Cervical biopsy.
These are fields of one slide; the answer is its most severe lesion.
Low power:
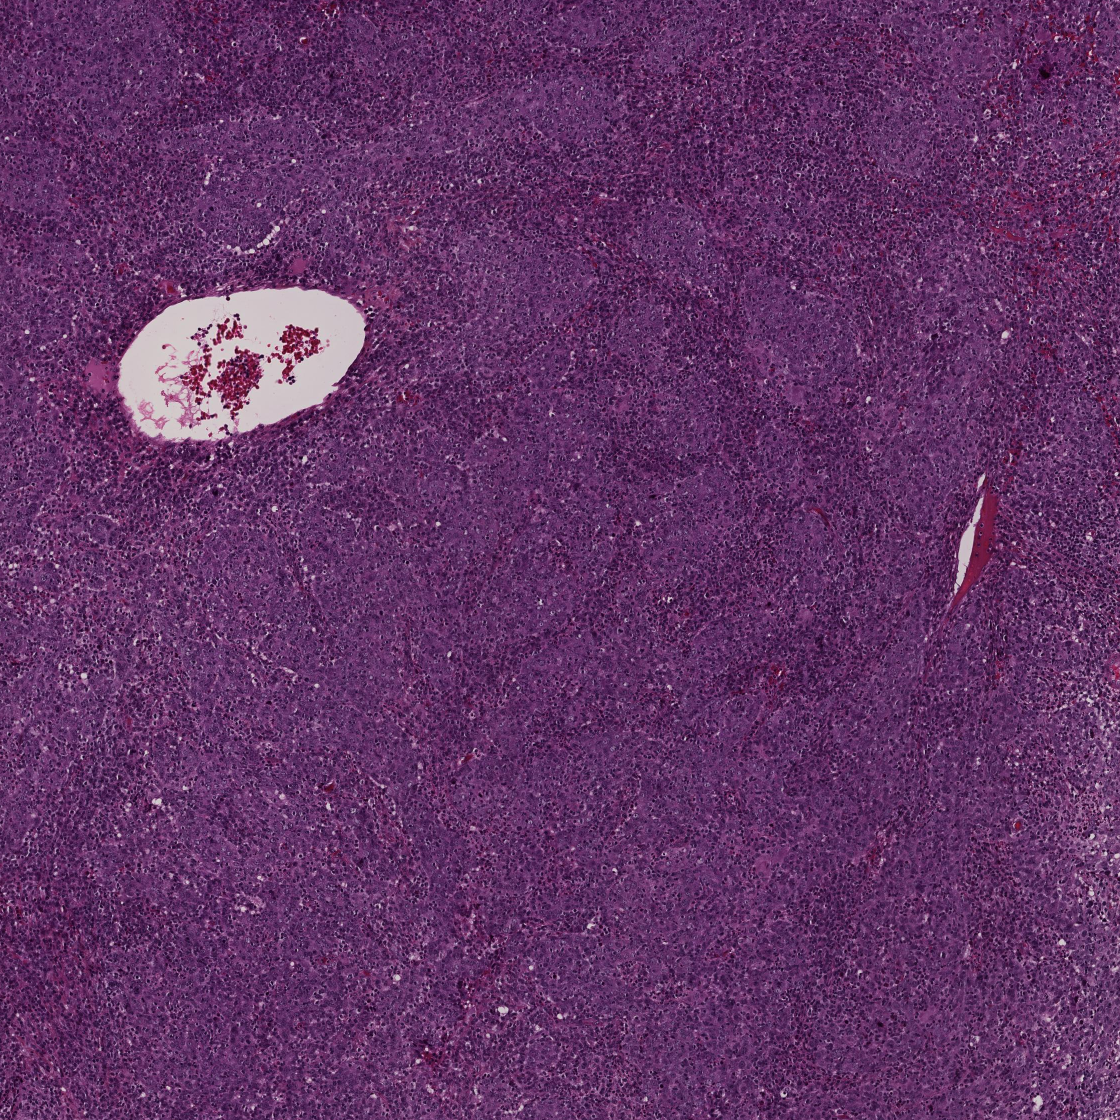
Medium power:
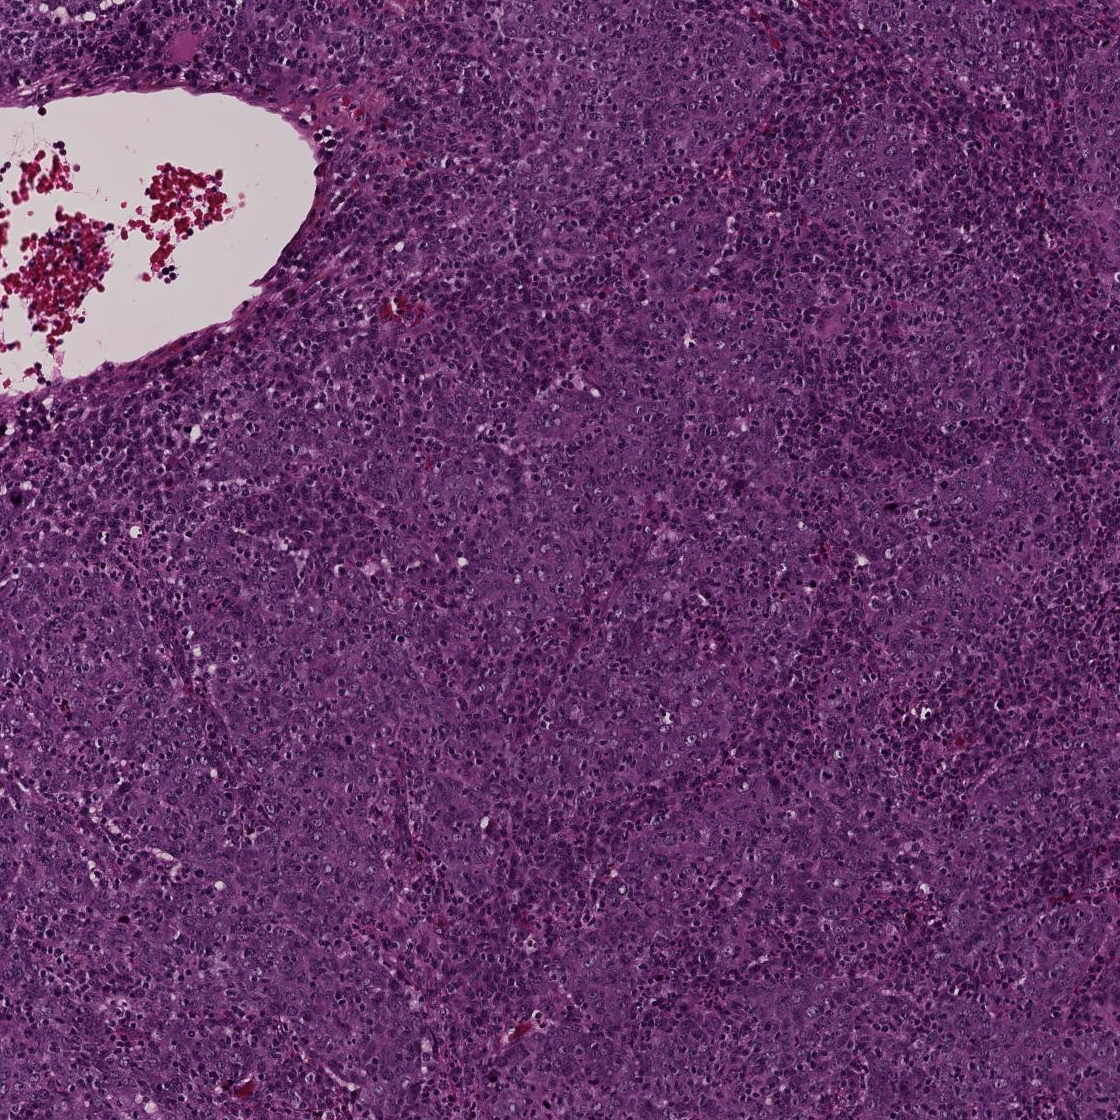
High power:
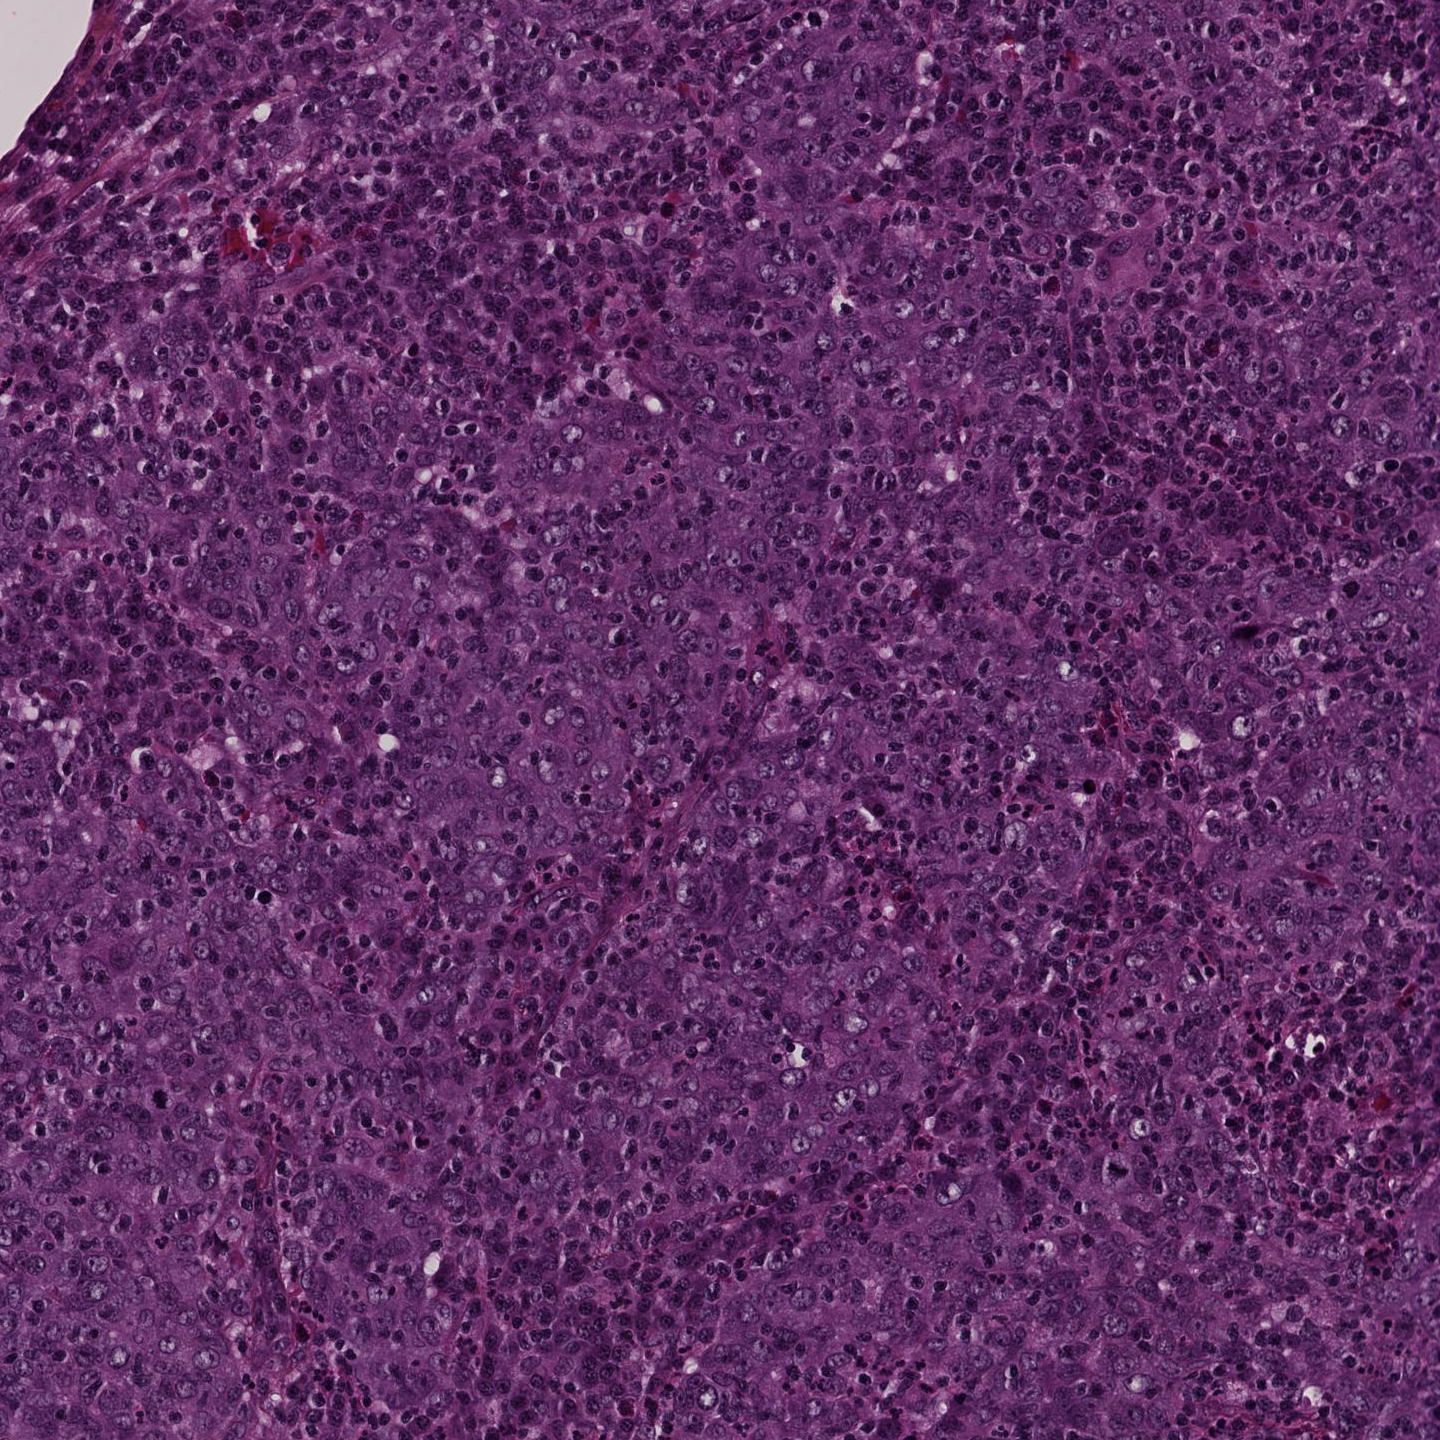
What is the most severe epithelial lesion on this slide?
Slide grade: invasive cancer (squamous carcinoma).